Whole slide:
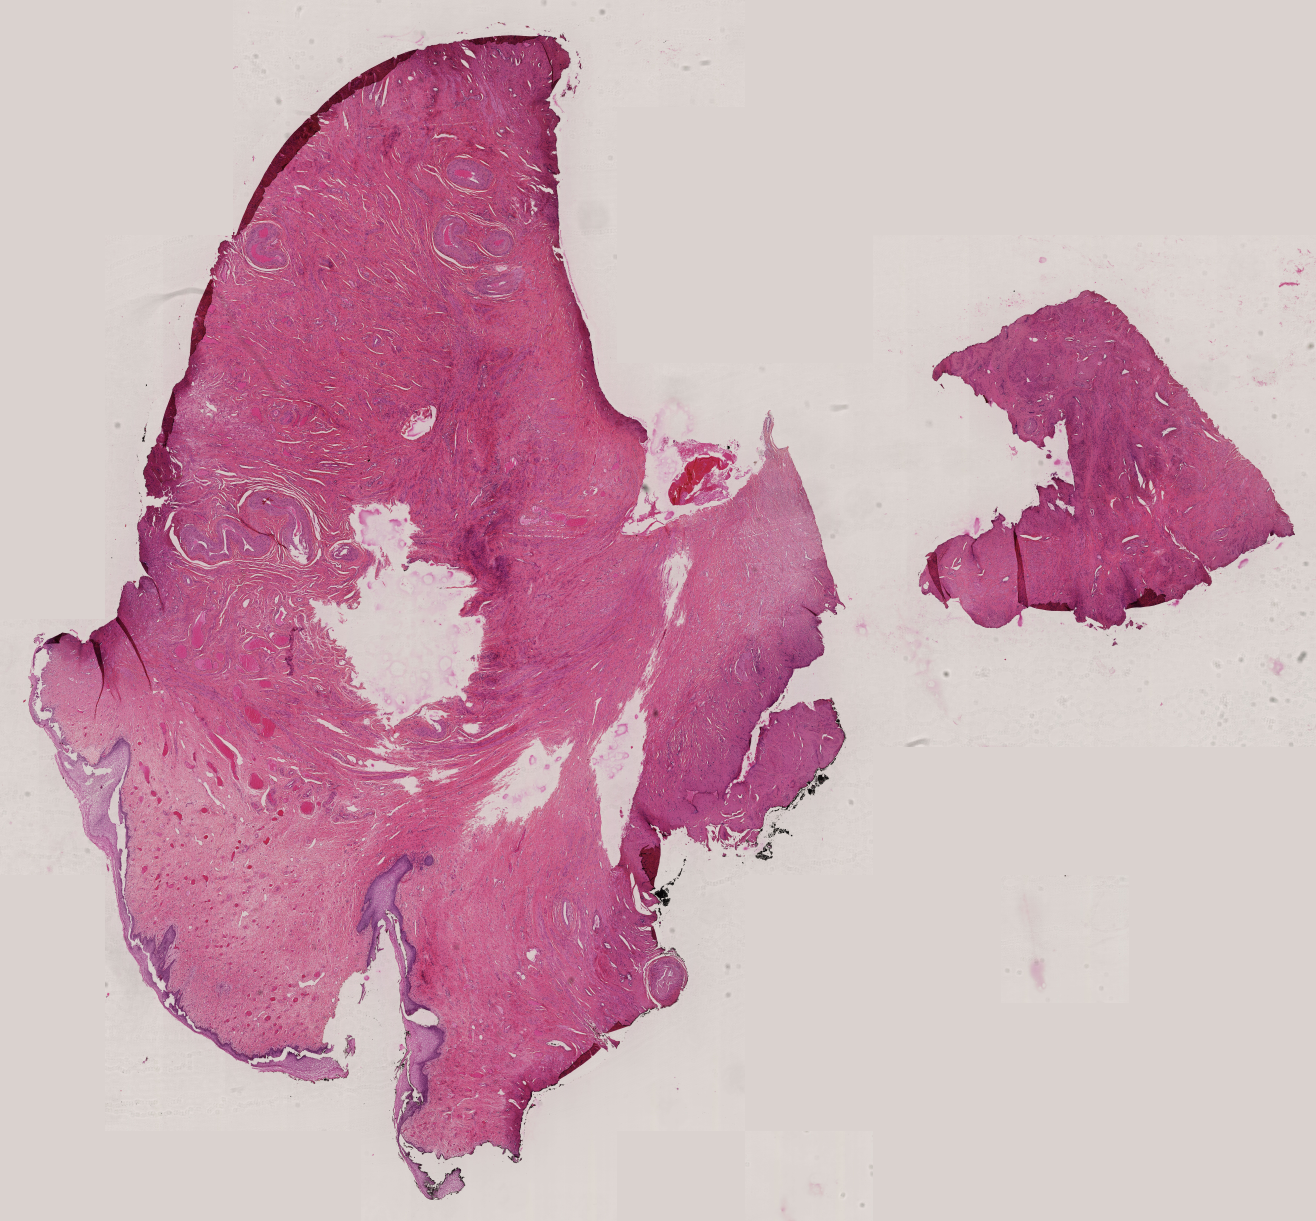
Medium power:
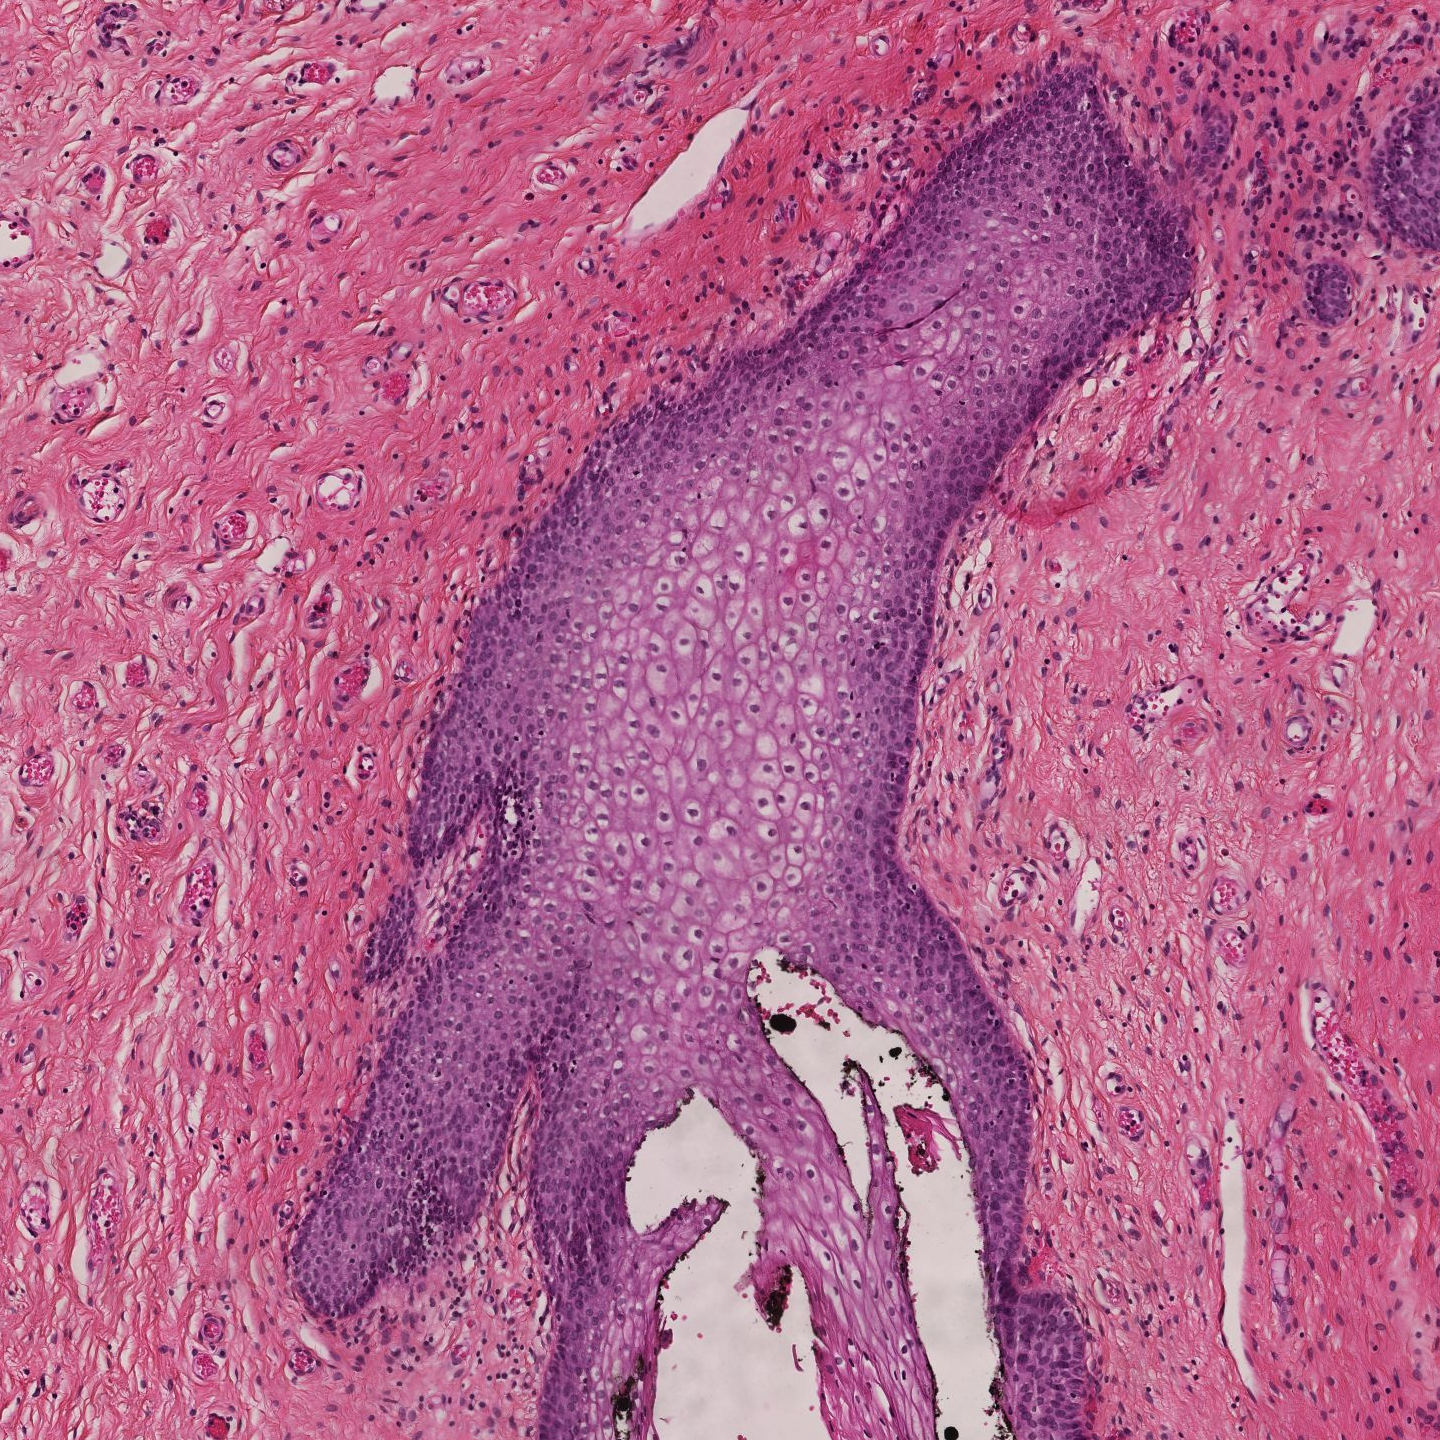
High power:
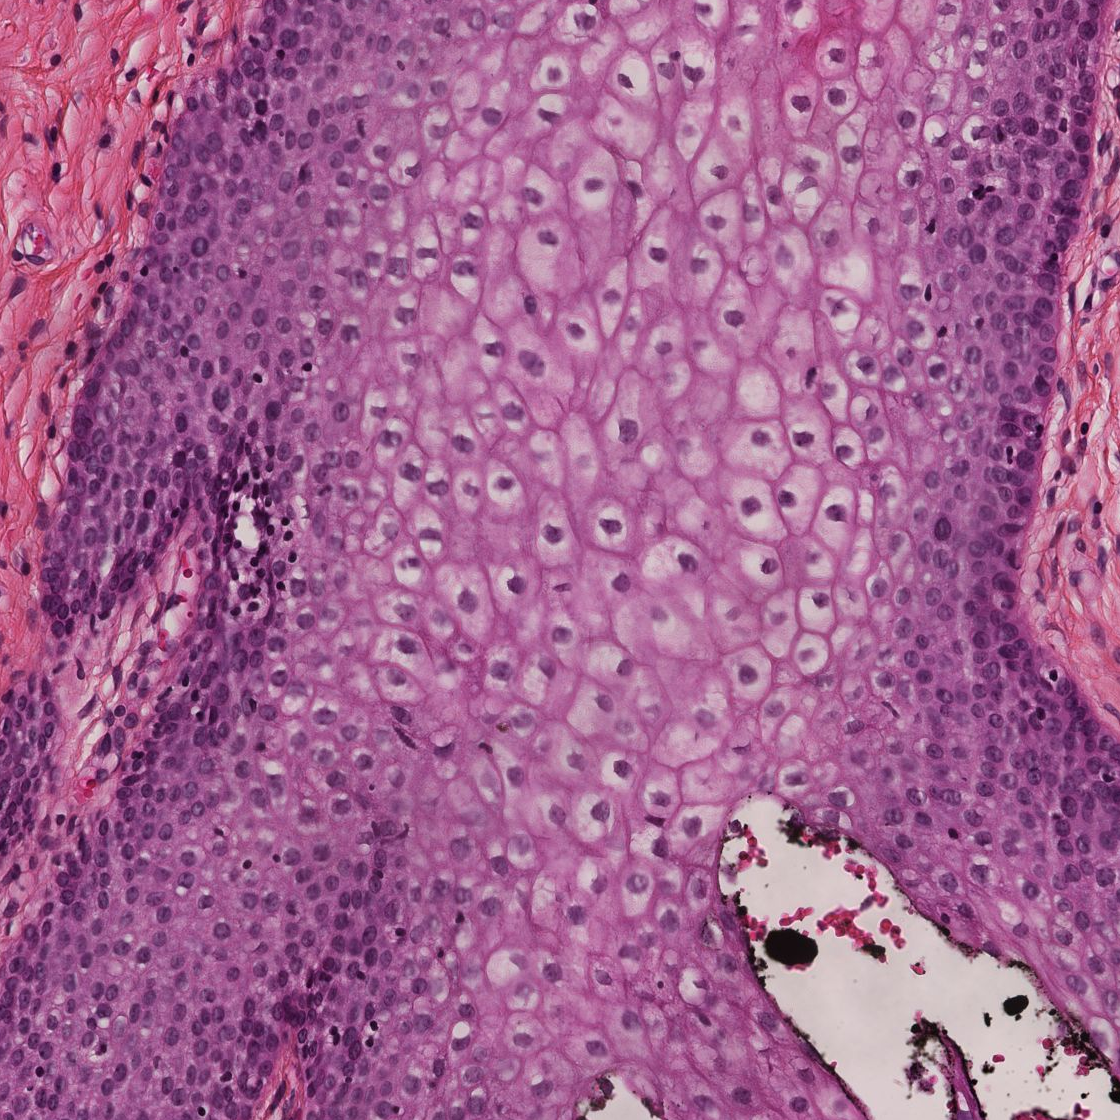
Cervical conization.
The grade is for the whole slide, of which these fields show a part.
Slide grade: benign.